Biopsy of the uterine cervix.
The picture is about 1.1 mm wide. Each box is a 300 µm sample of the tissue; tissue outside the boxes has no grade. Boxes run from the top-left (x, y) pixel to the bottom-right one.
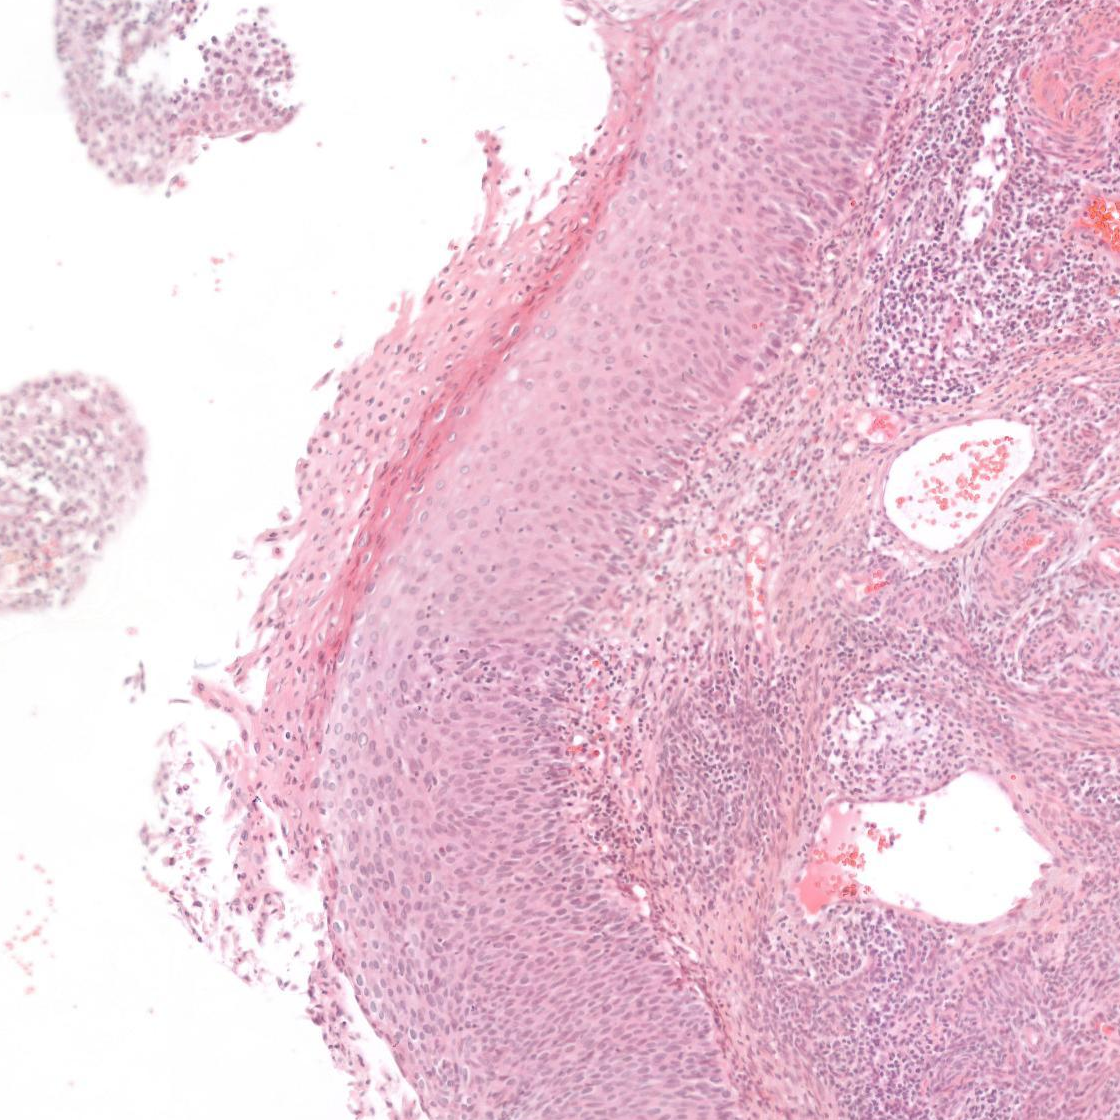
High-grade squamous intraepithelial lesion: (518, 190) to (828, 499); (325, 774) to (634, 1083)